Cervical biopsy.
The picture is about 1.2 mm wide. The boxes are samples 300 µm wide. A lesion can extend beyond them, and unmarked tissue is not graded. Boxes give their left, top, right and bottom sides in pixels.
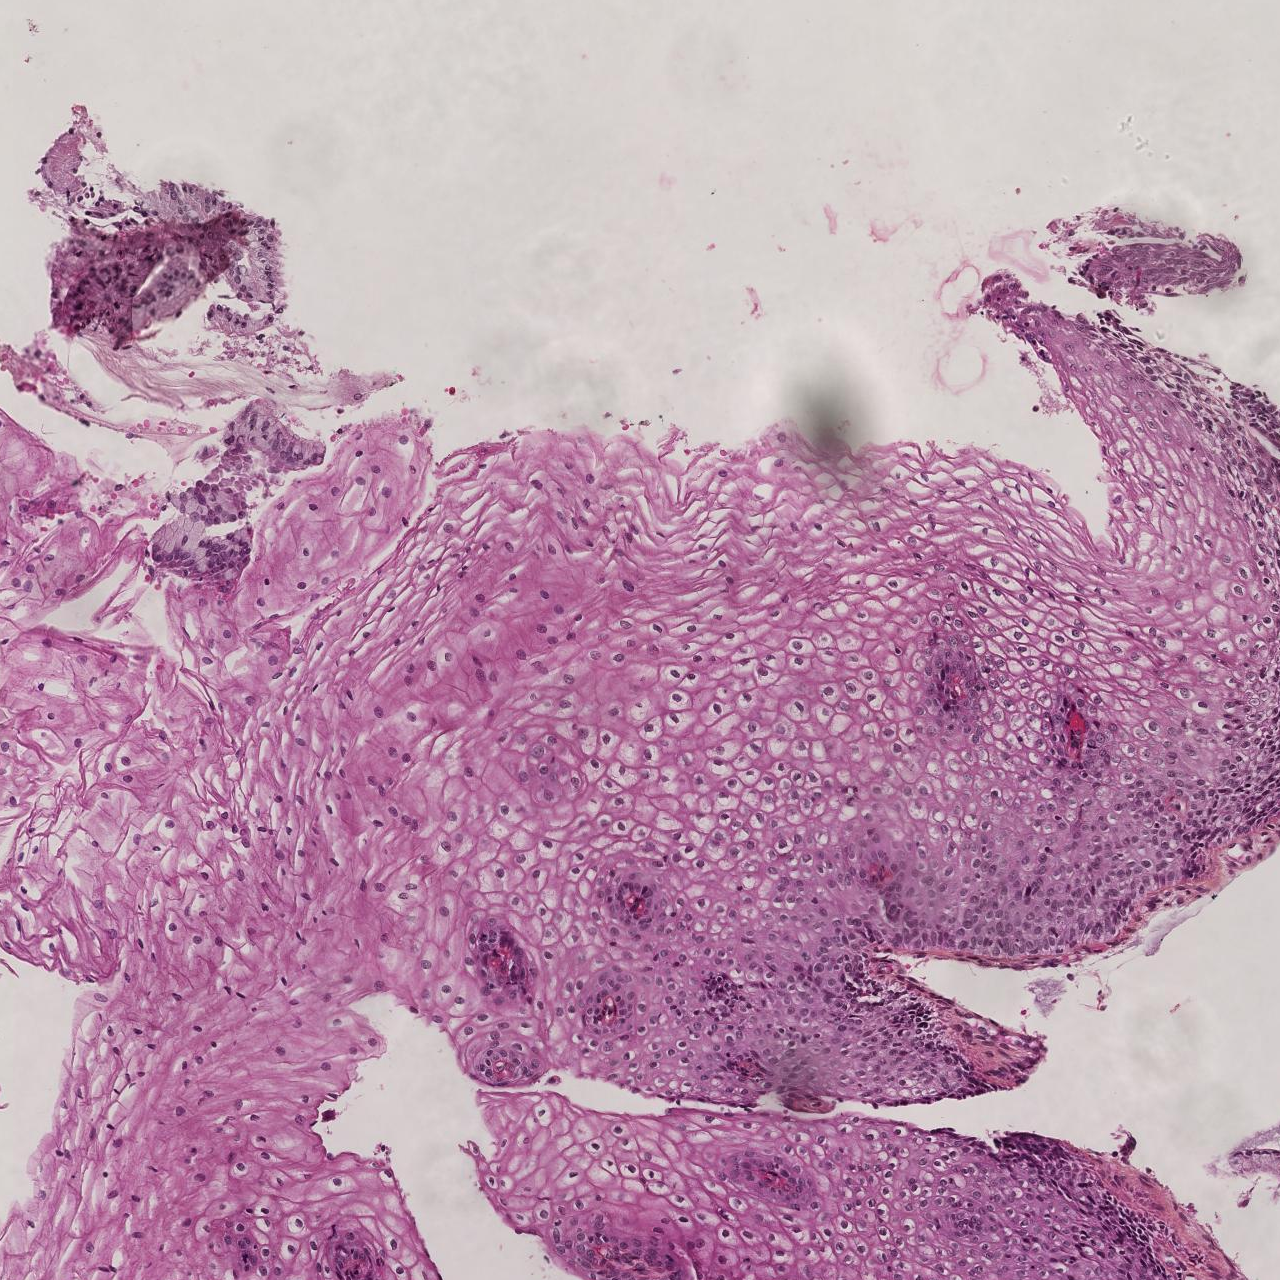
Benign (normal or subnormal): left=780, top=518, right=1112, bottom=849